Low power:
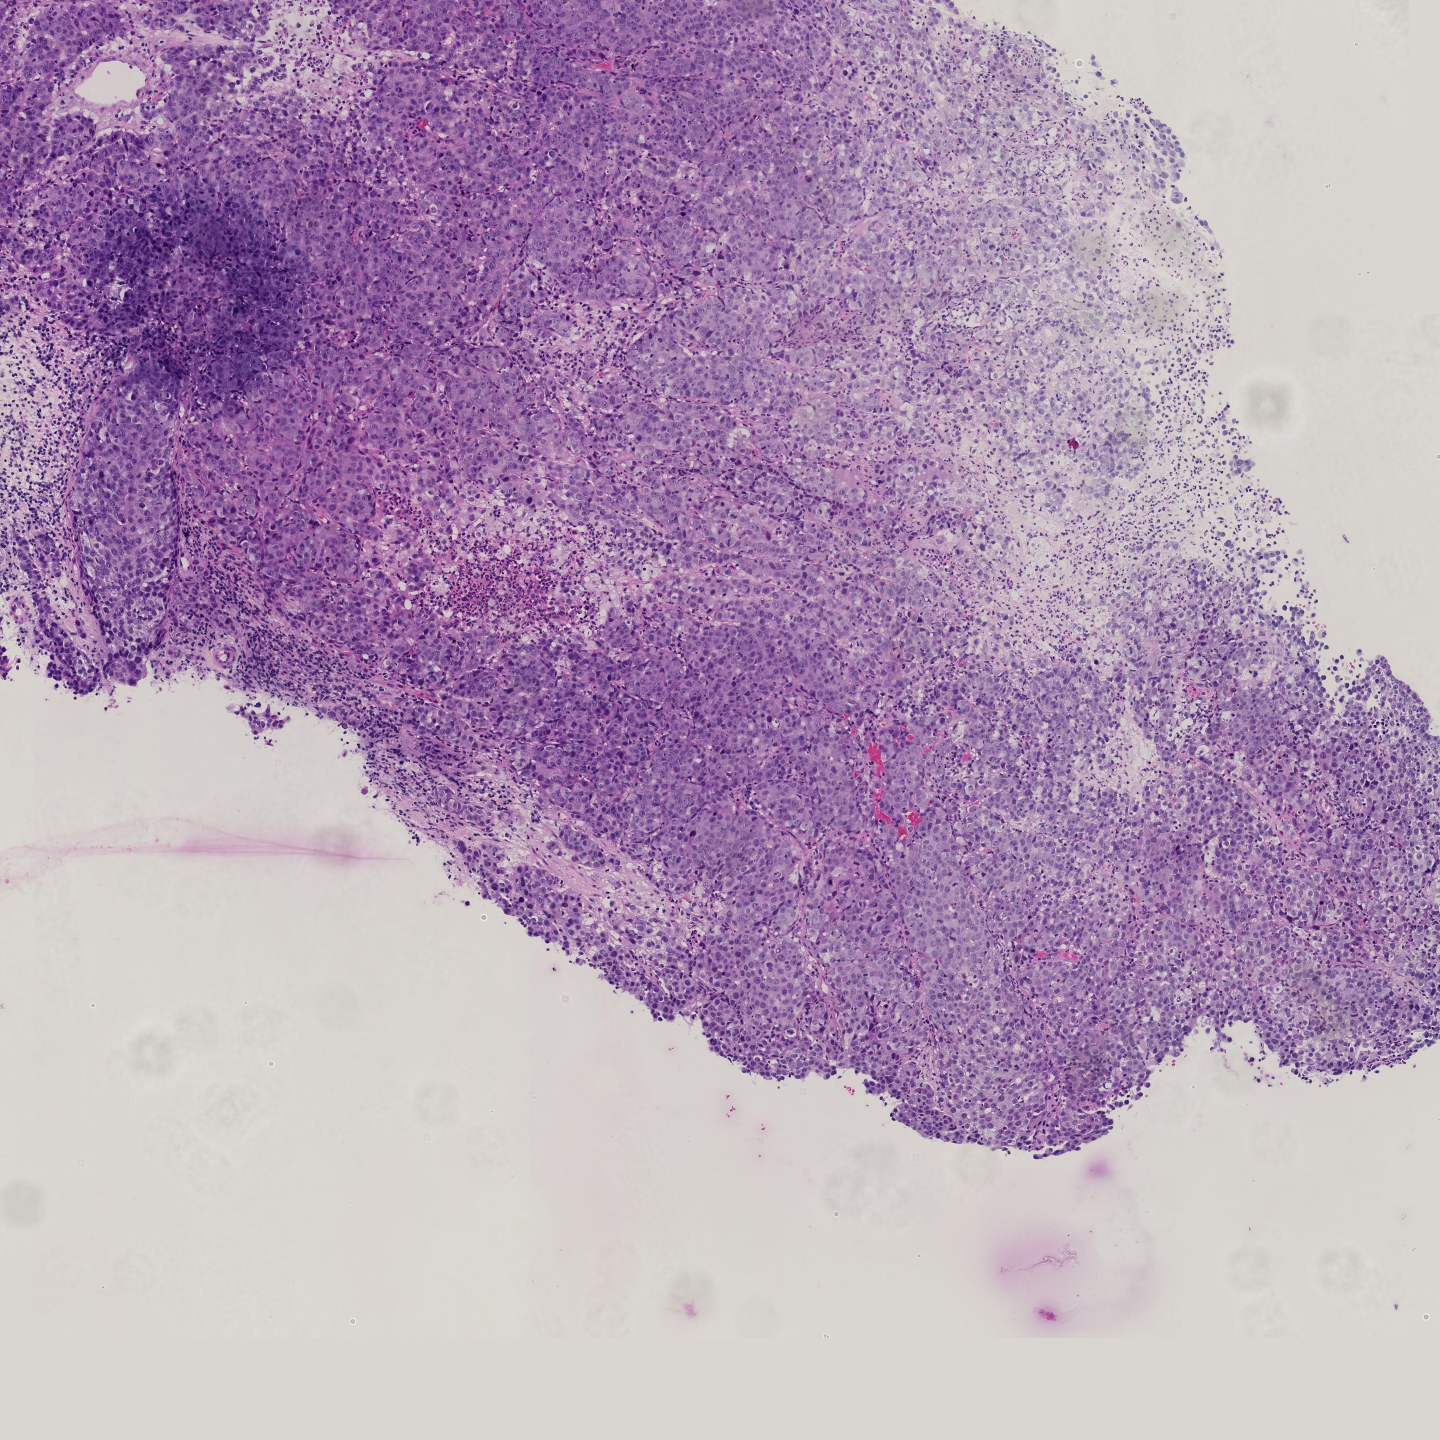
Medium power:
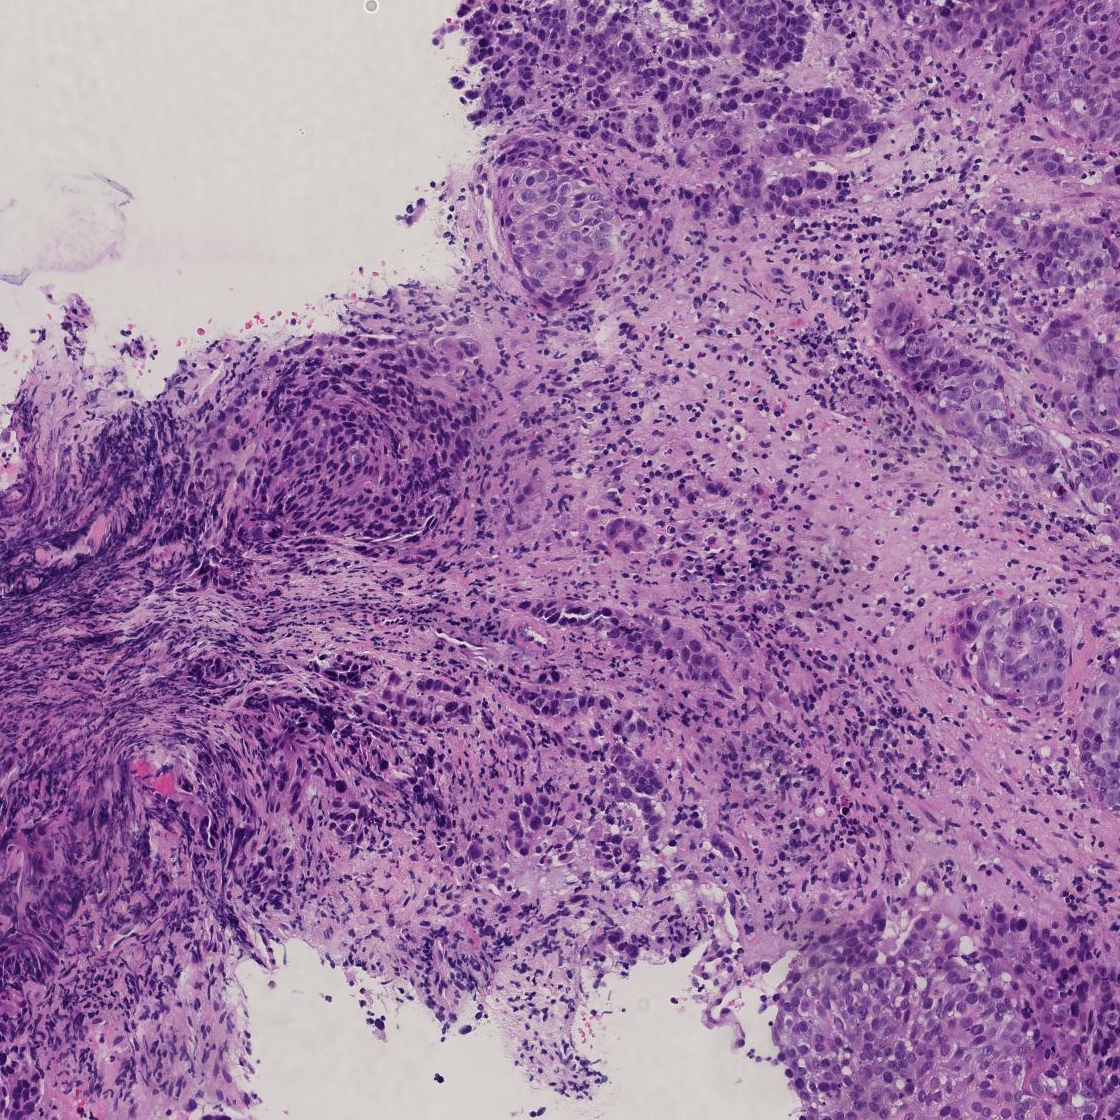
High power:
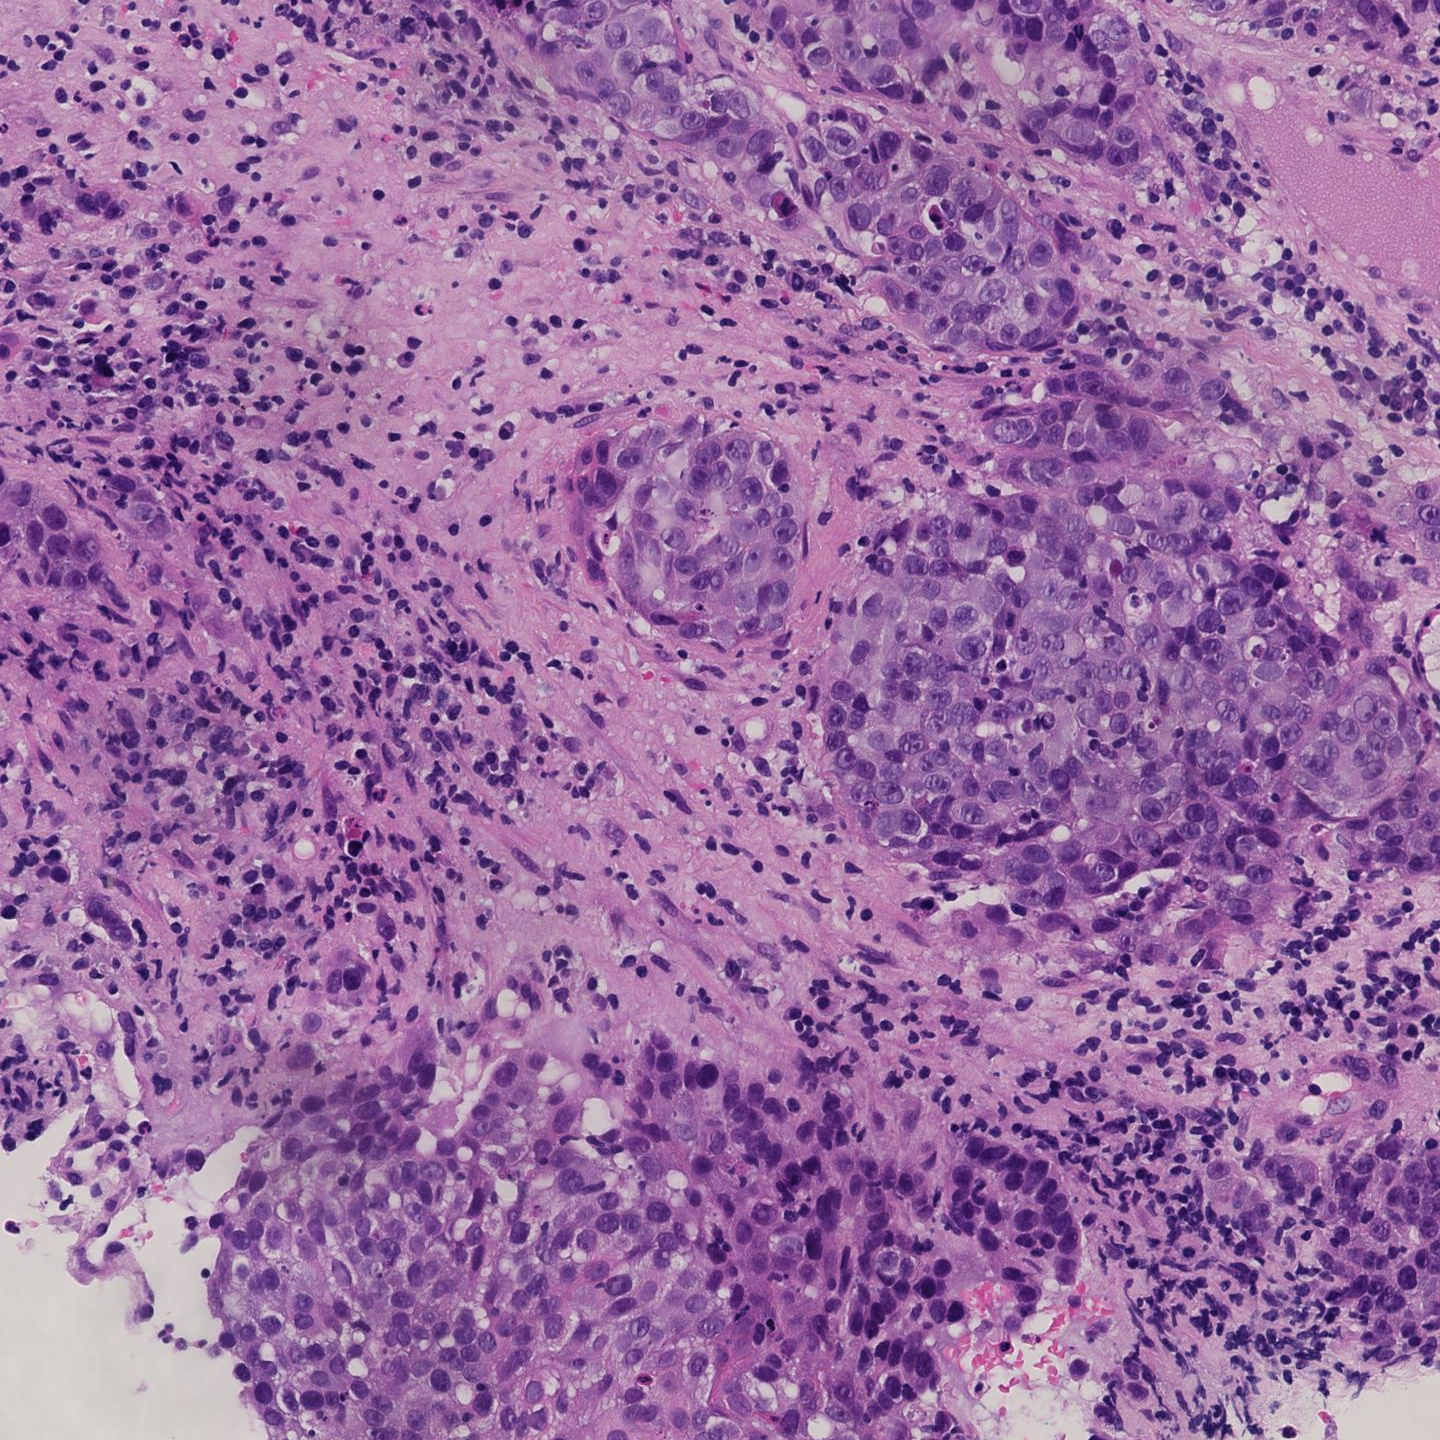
Cervical biopsy.
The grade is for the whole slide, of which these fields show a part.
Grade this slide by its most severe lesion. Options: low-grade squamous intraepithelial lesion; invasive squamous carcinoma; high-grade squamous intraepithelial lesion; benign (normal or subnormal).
Invasive squamous carcinoma.